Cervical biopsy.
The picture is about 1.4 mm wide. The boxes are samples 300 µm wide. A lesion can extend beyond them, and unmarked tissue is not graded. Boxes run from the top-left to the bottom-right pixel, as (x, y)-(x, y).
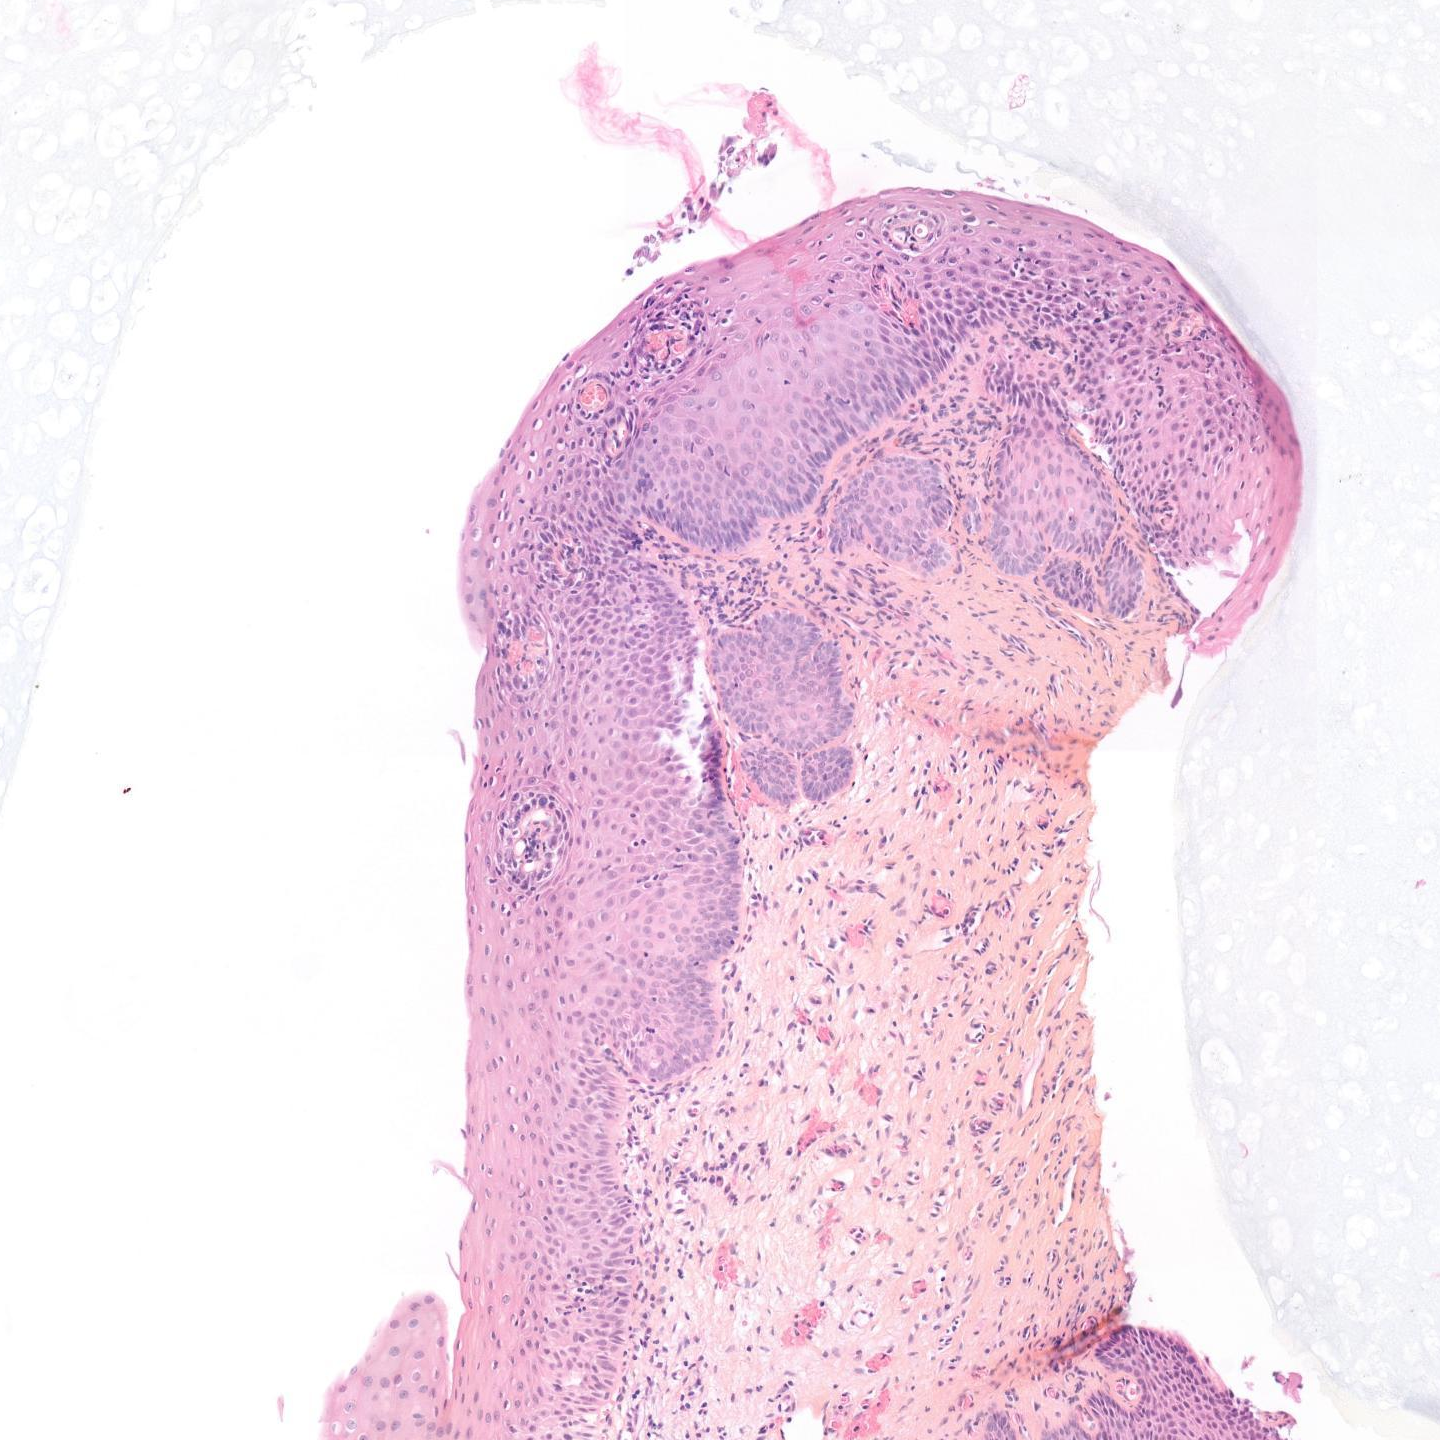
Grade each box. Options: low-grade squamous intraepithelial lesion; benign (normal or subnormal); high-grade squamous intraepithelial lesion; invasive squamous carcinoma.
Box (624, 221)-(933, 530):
Benign (normal or subnormal).
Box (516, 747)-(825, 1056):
Benign (normal or subnormal).